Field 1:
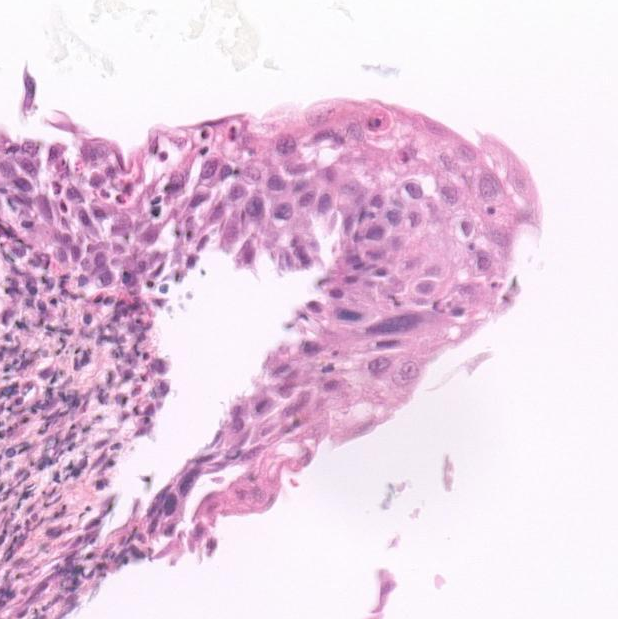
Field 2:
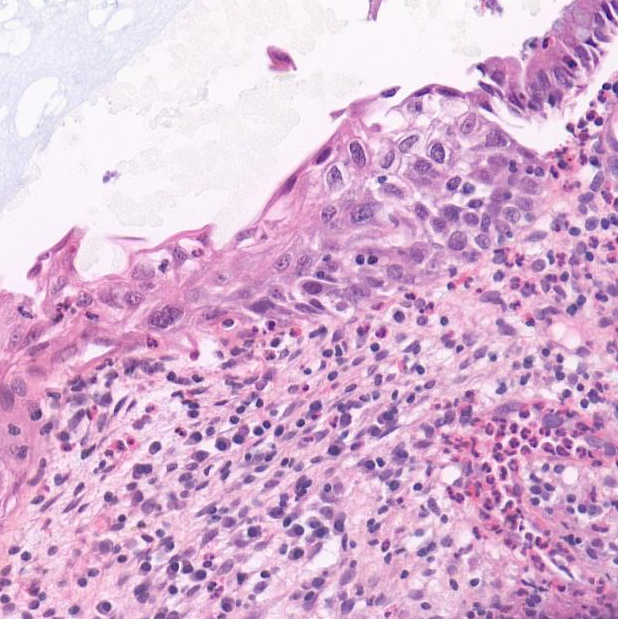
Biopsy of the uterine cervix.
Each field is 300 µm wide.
Field 1: low-grade squamous intraepithelial lesion.
Field 2: low-grade squamous intraepithelial lesion.